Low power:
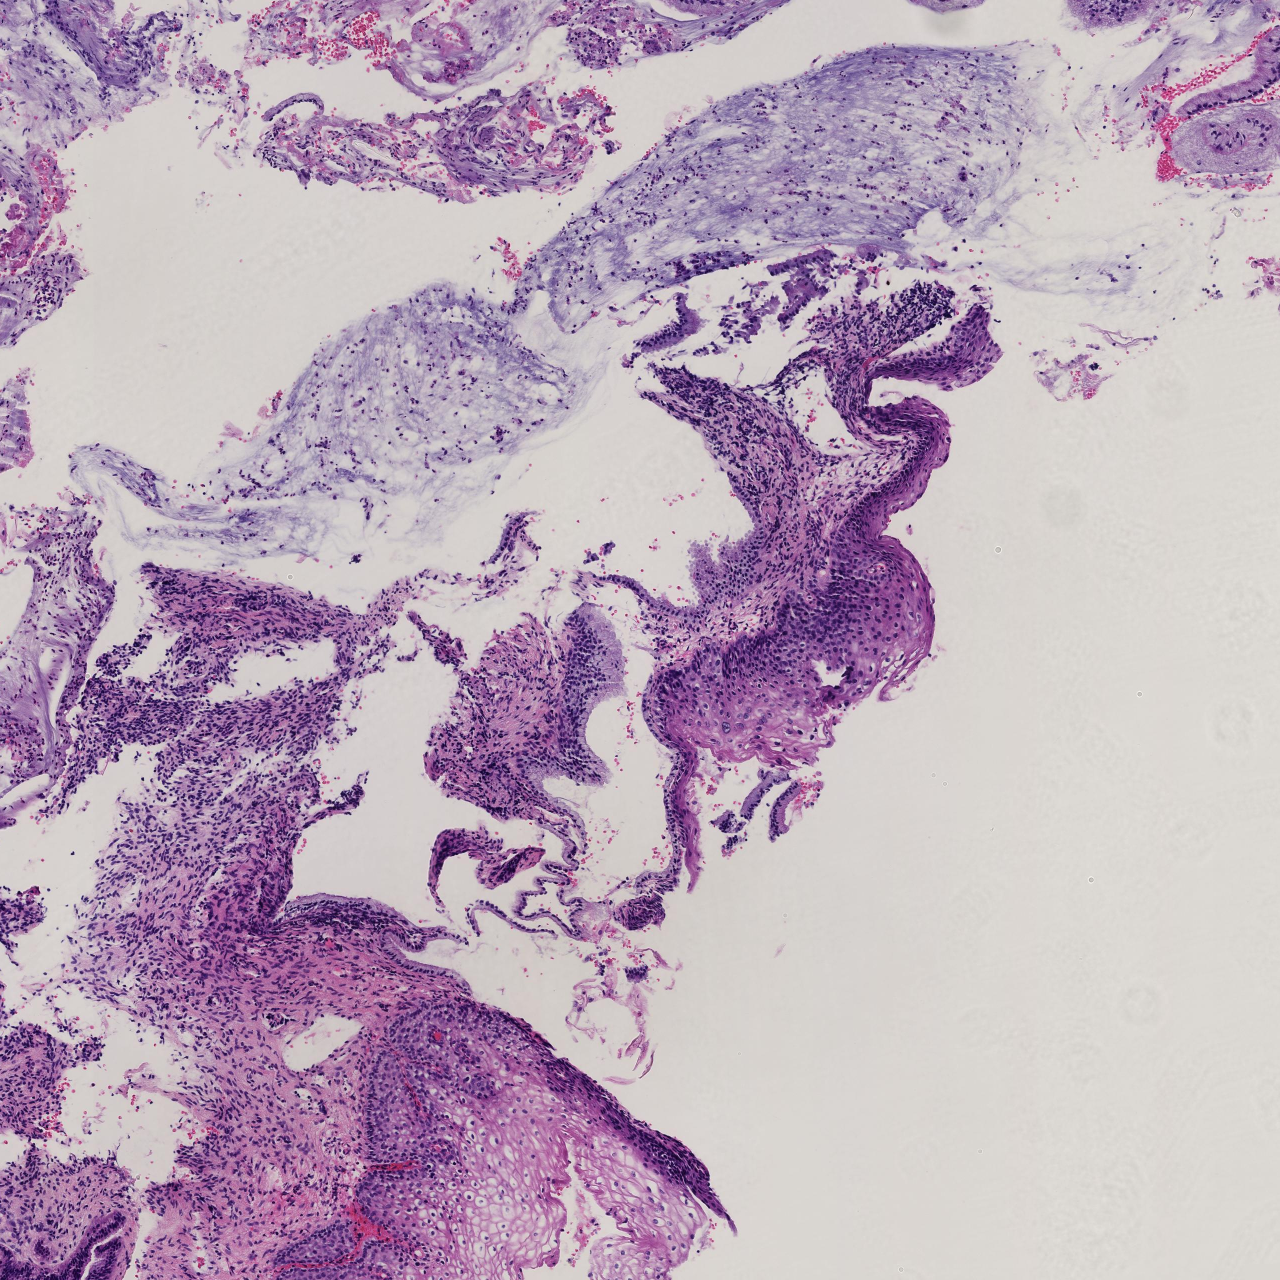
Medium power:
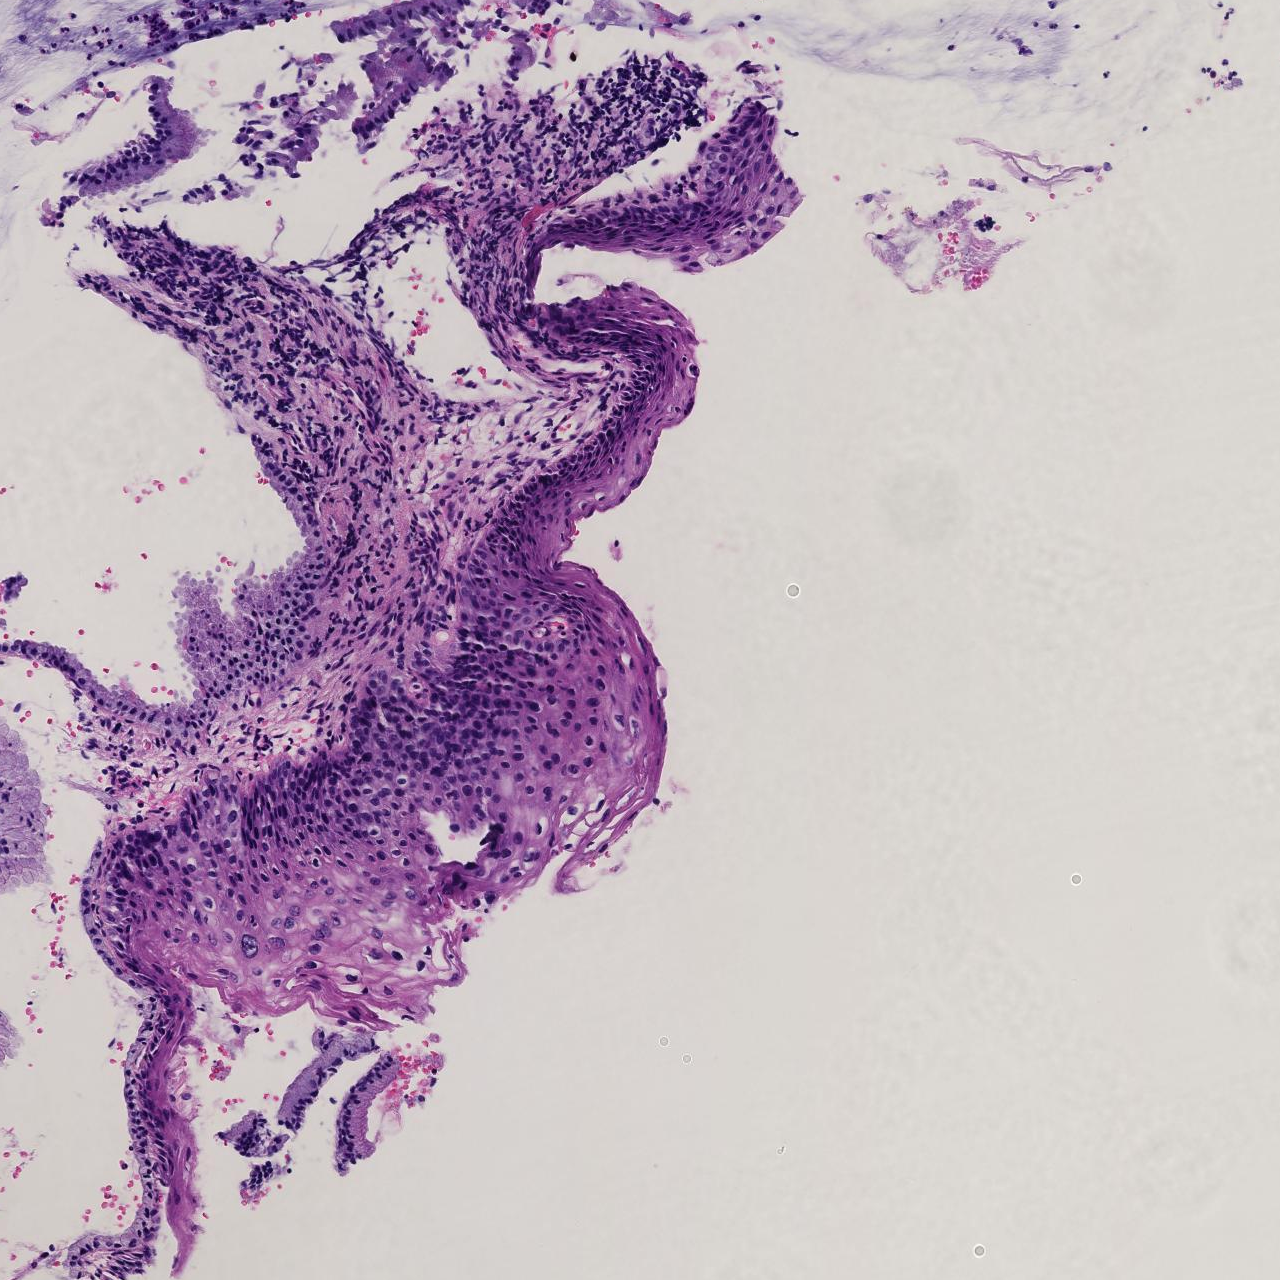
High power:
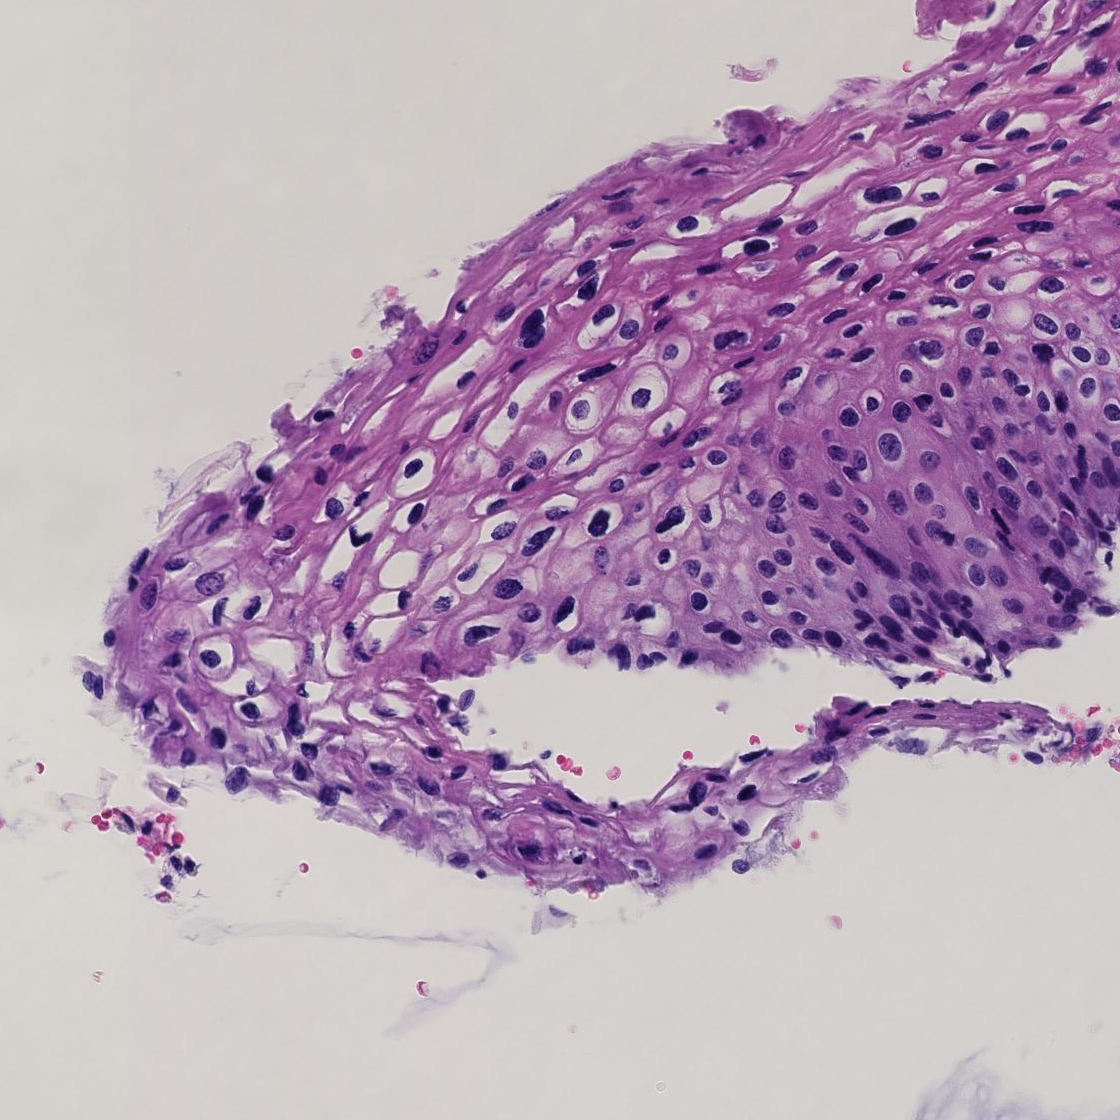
Biopsy of the uterine cervix.
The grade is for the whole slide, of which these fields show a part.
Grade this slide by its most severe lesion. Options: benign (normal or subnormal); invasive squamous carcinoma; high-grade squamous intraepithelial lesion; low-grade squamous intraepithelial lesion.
Low-grade squamous intraepithelial lesion.